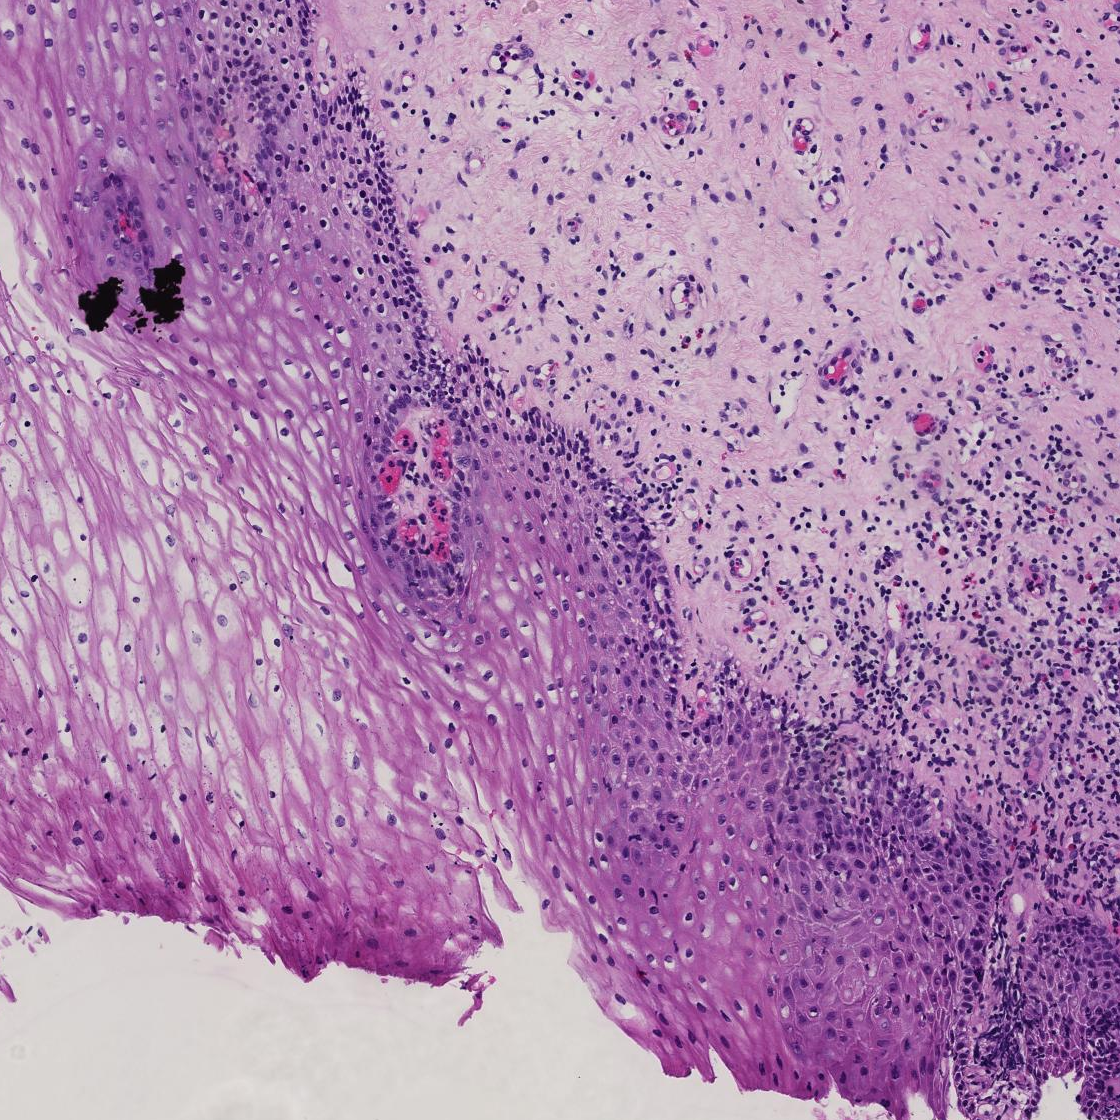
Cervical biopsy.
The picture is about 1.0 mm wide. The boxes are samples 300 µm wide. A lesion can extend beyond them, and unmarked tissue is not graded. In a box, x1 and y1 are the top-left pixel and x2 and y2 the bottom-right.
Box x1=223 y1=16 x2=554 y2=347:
Benign (normal or subnormal).
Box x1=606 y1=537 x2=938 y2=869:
Benign (normal or subnormal).